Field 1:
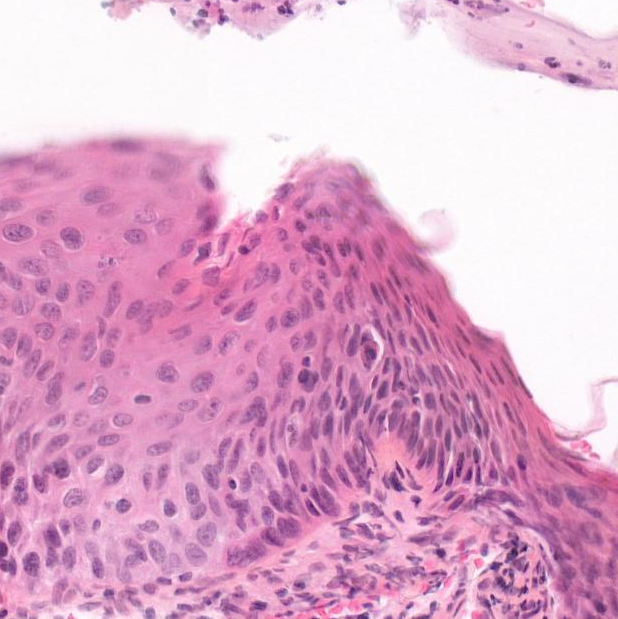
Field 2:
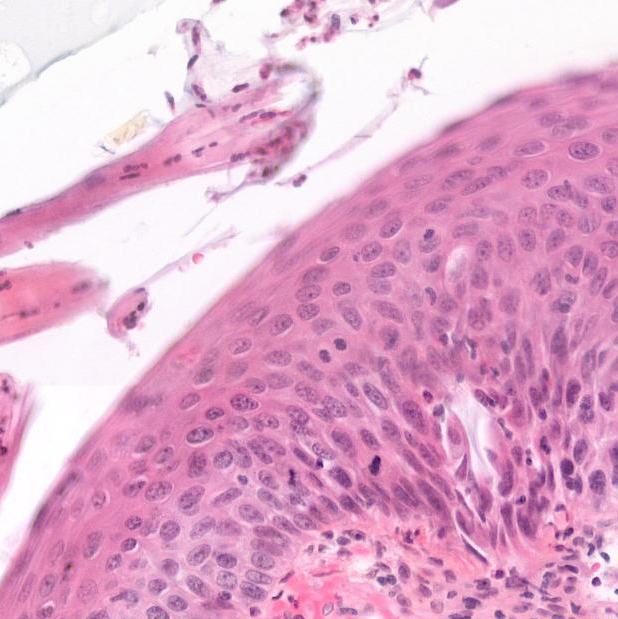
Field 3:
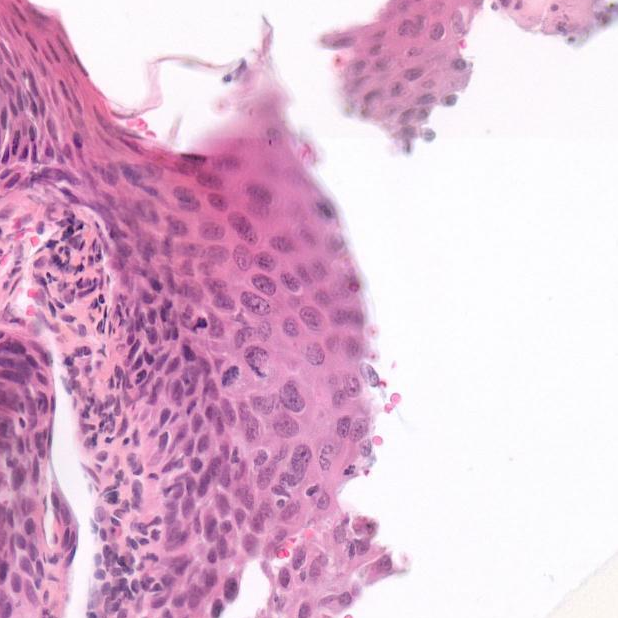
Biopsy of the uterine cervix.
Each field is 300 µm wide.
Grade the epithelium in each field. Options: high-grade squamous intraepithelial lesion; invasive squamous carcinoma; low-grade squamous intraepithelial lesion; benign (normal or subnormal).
Field 1: high-grade squamous intraepithelial lesion.
Field 2: high-grade squamous intraepithelial lesion.
Field 3: high-grade squamous intraepithelial lesion.